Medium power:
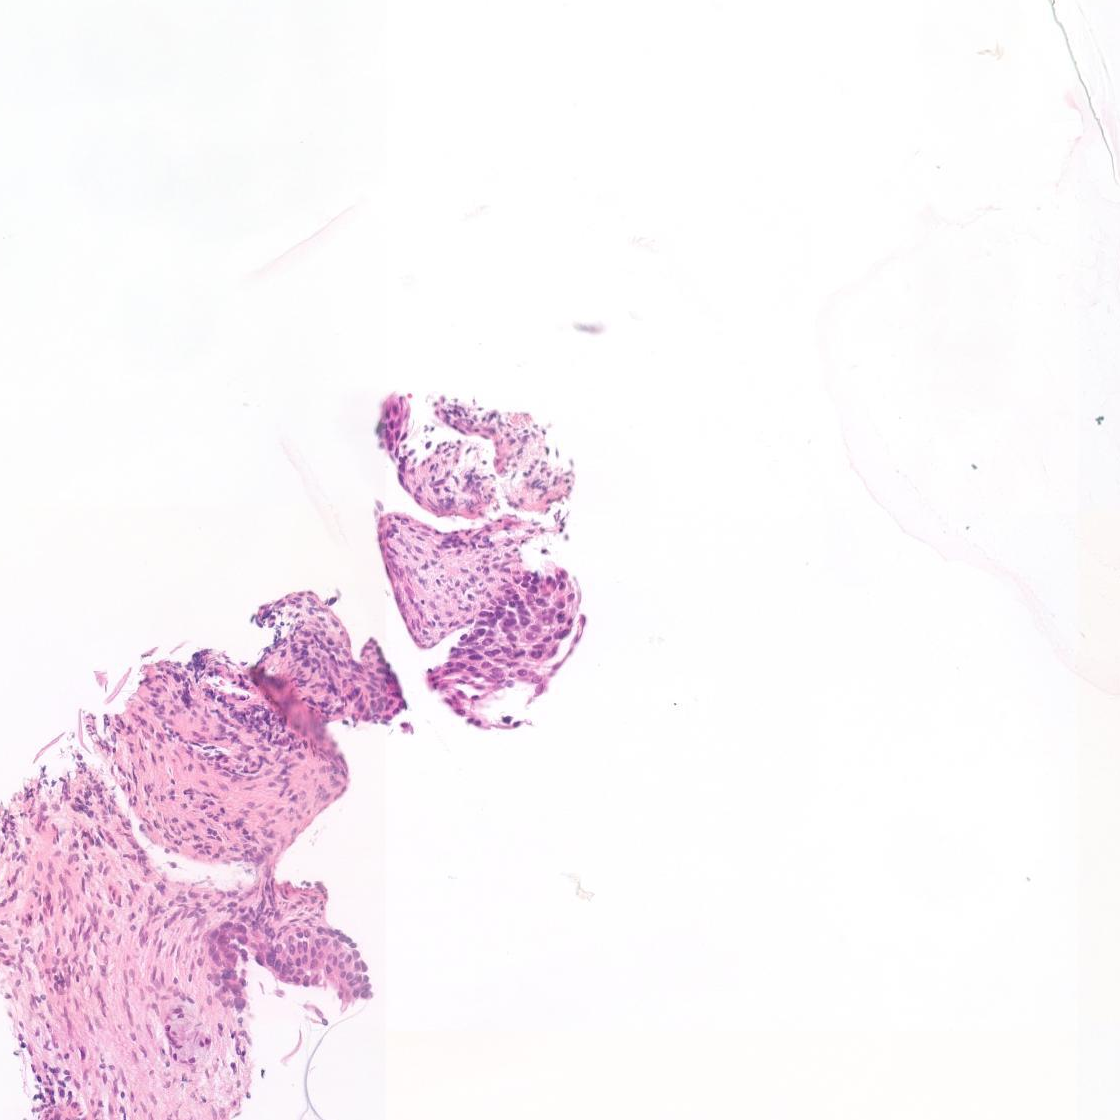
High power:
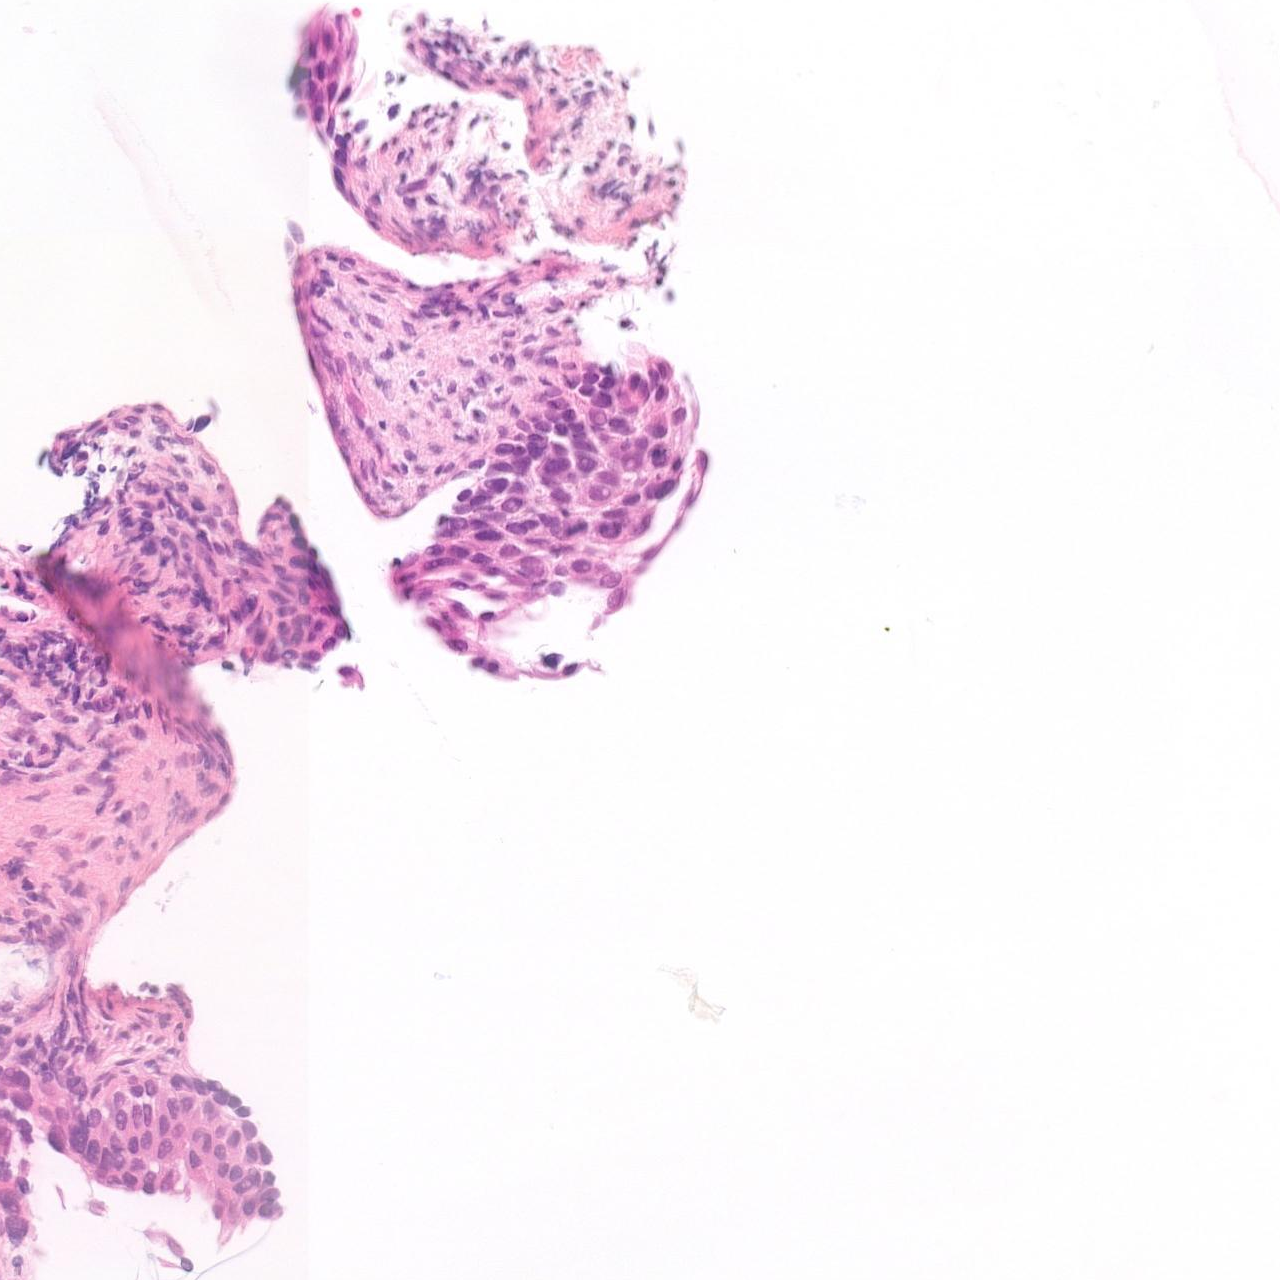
Biopsy of the uterine cervix.
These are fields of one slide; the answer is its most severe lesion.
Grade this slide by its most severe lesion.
Most severe finding on the slide: HSIL (high-grade squamous intraepithelial lesion).